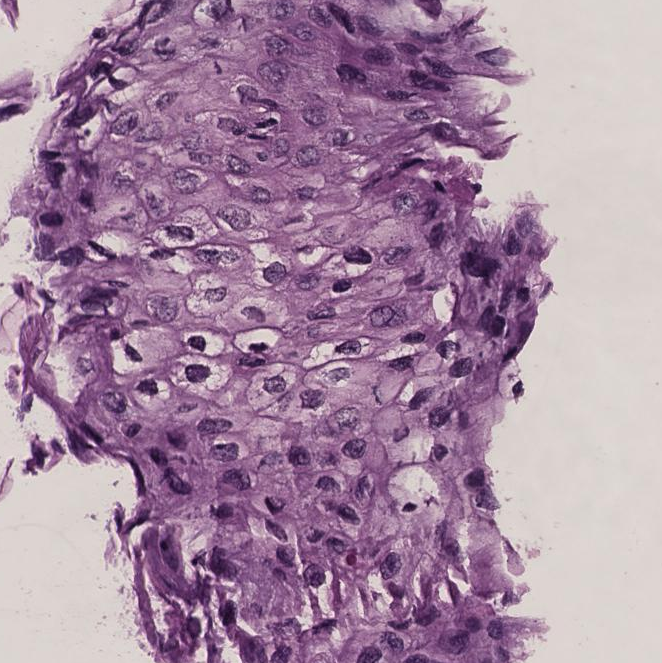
Biopsy of the uterine cervix.
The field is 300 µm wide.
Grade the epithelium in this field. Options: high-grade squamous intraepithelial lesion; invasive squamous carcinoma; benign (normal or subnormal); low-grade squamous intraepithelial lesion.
Low-grade squamous intraepithelial lesion.